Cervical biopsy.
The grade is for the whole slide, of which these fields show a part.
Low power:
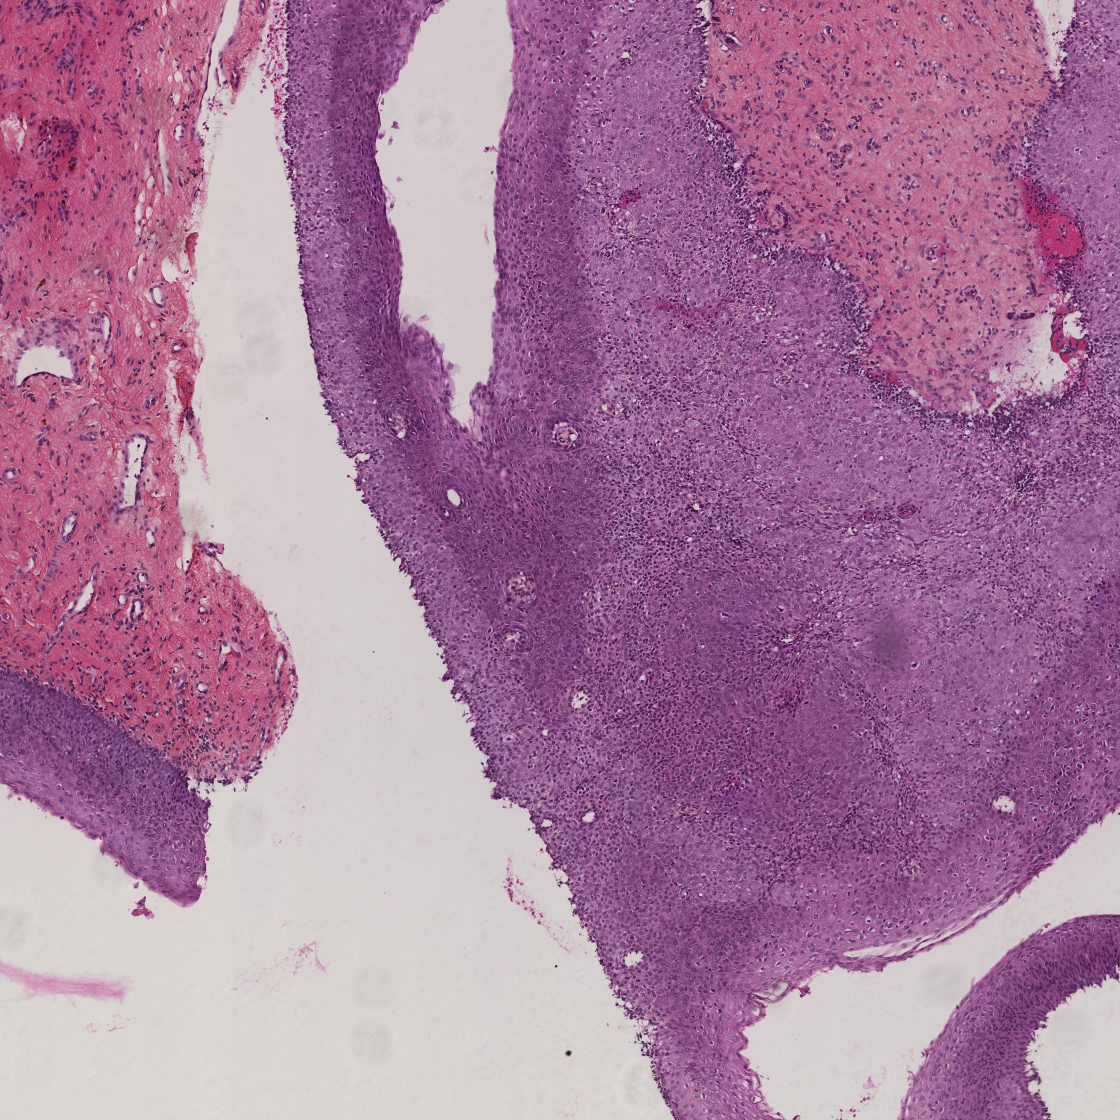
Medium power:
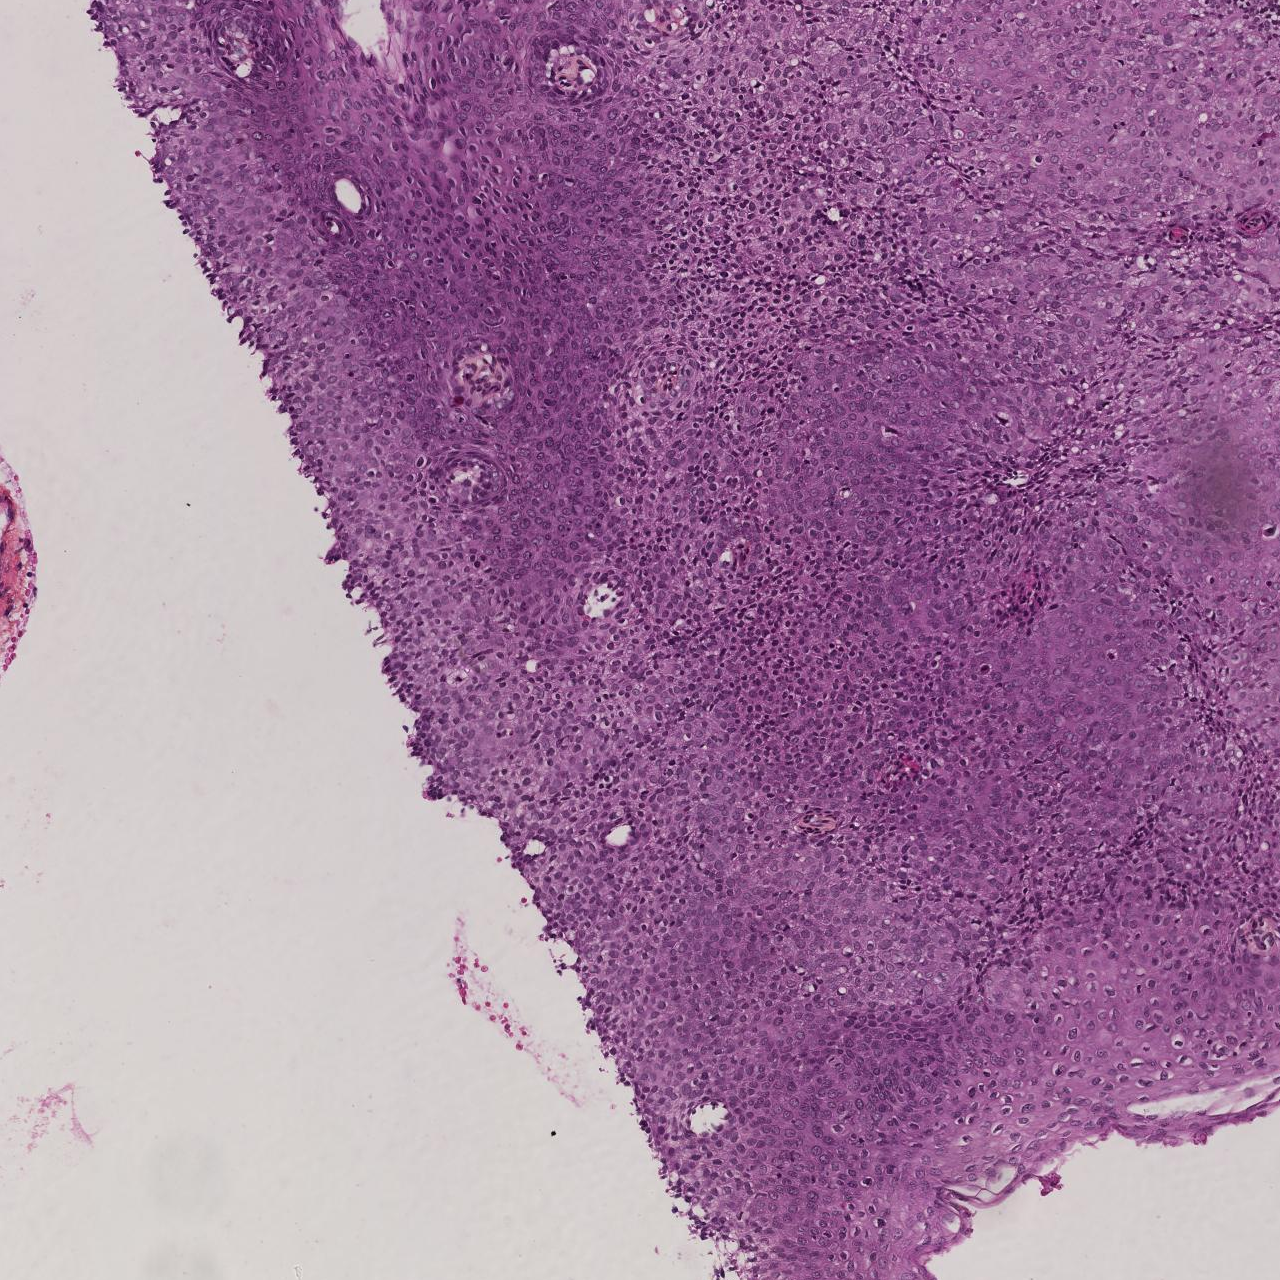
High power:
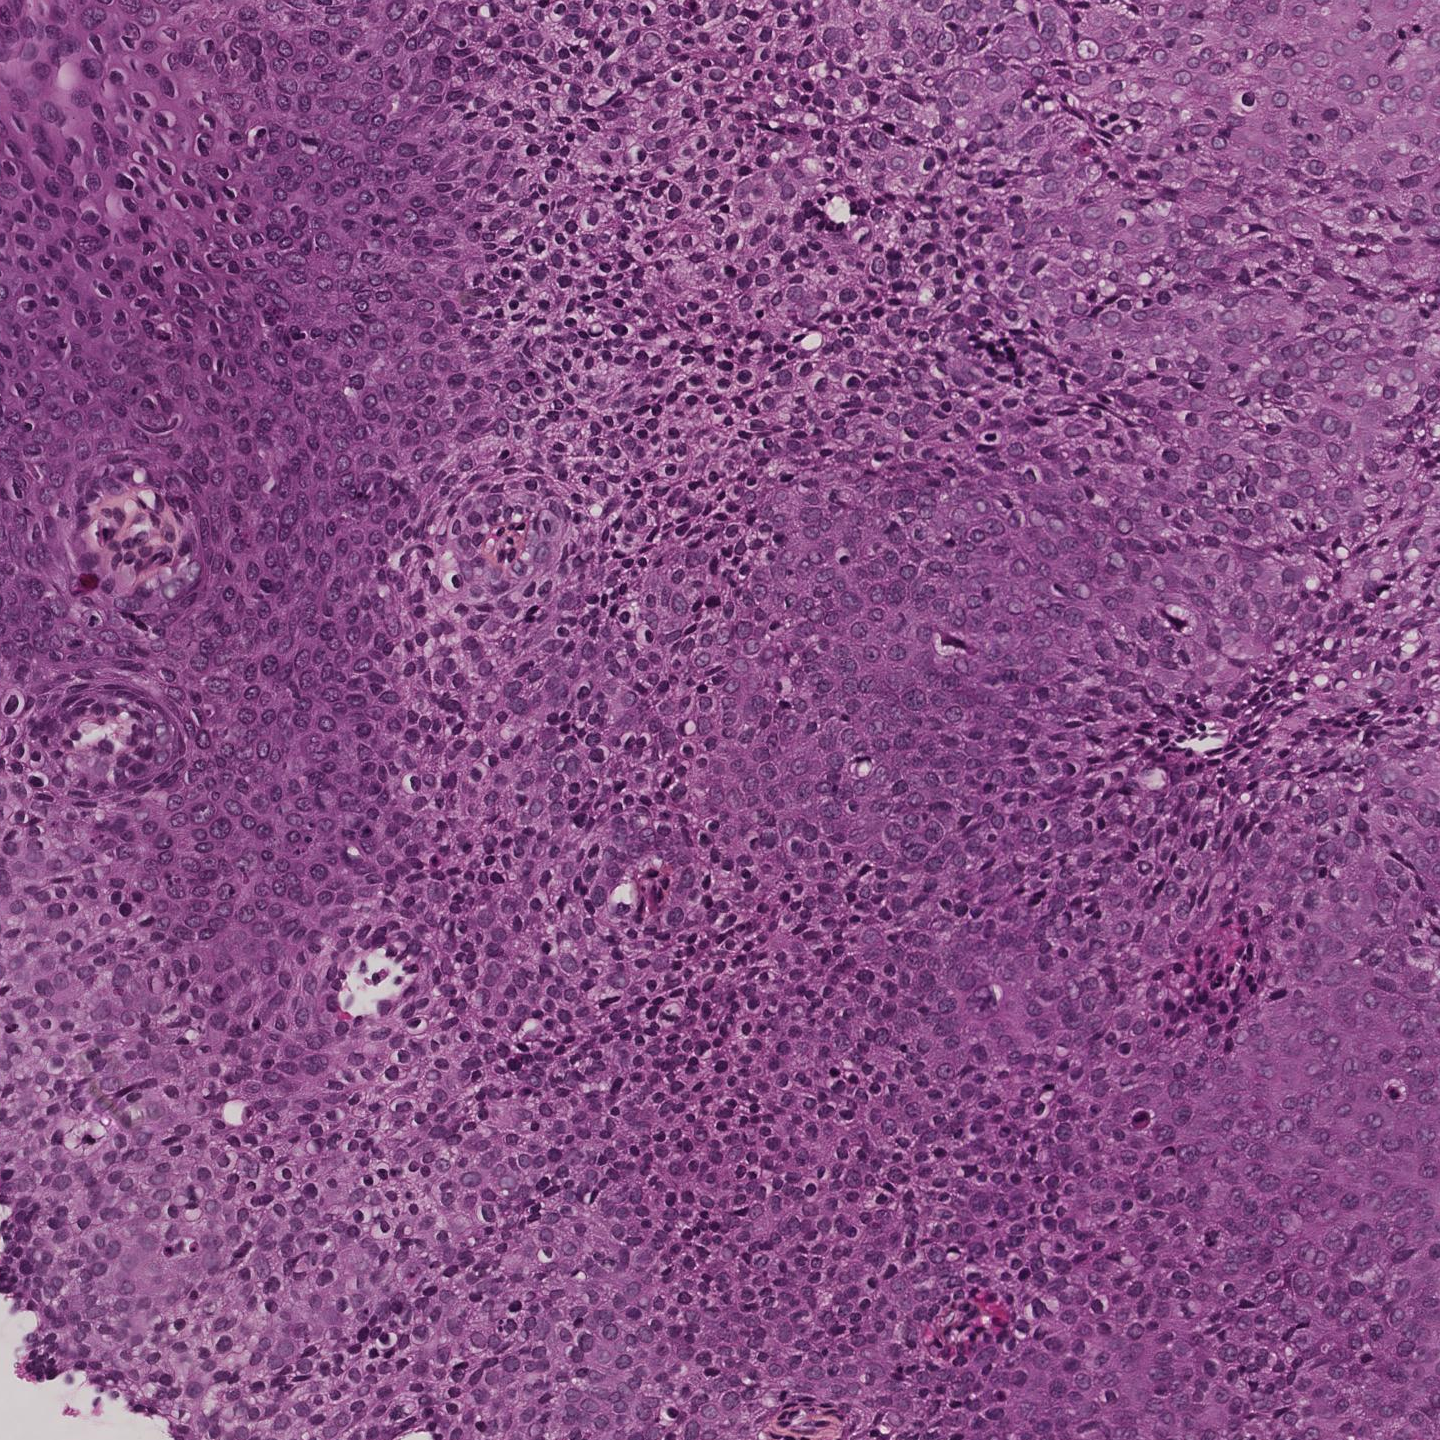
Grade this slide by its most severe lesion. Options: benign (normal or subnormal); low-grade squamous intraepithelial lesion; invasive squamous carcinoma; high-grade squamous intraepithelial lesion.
High-grade squamous intraepithelial lesion.